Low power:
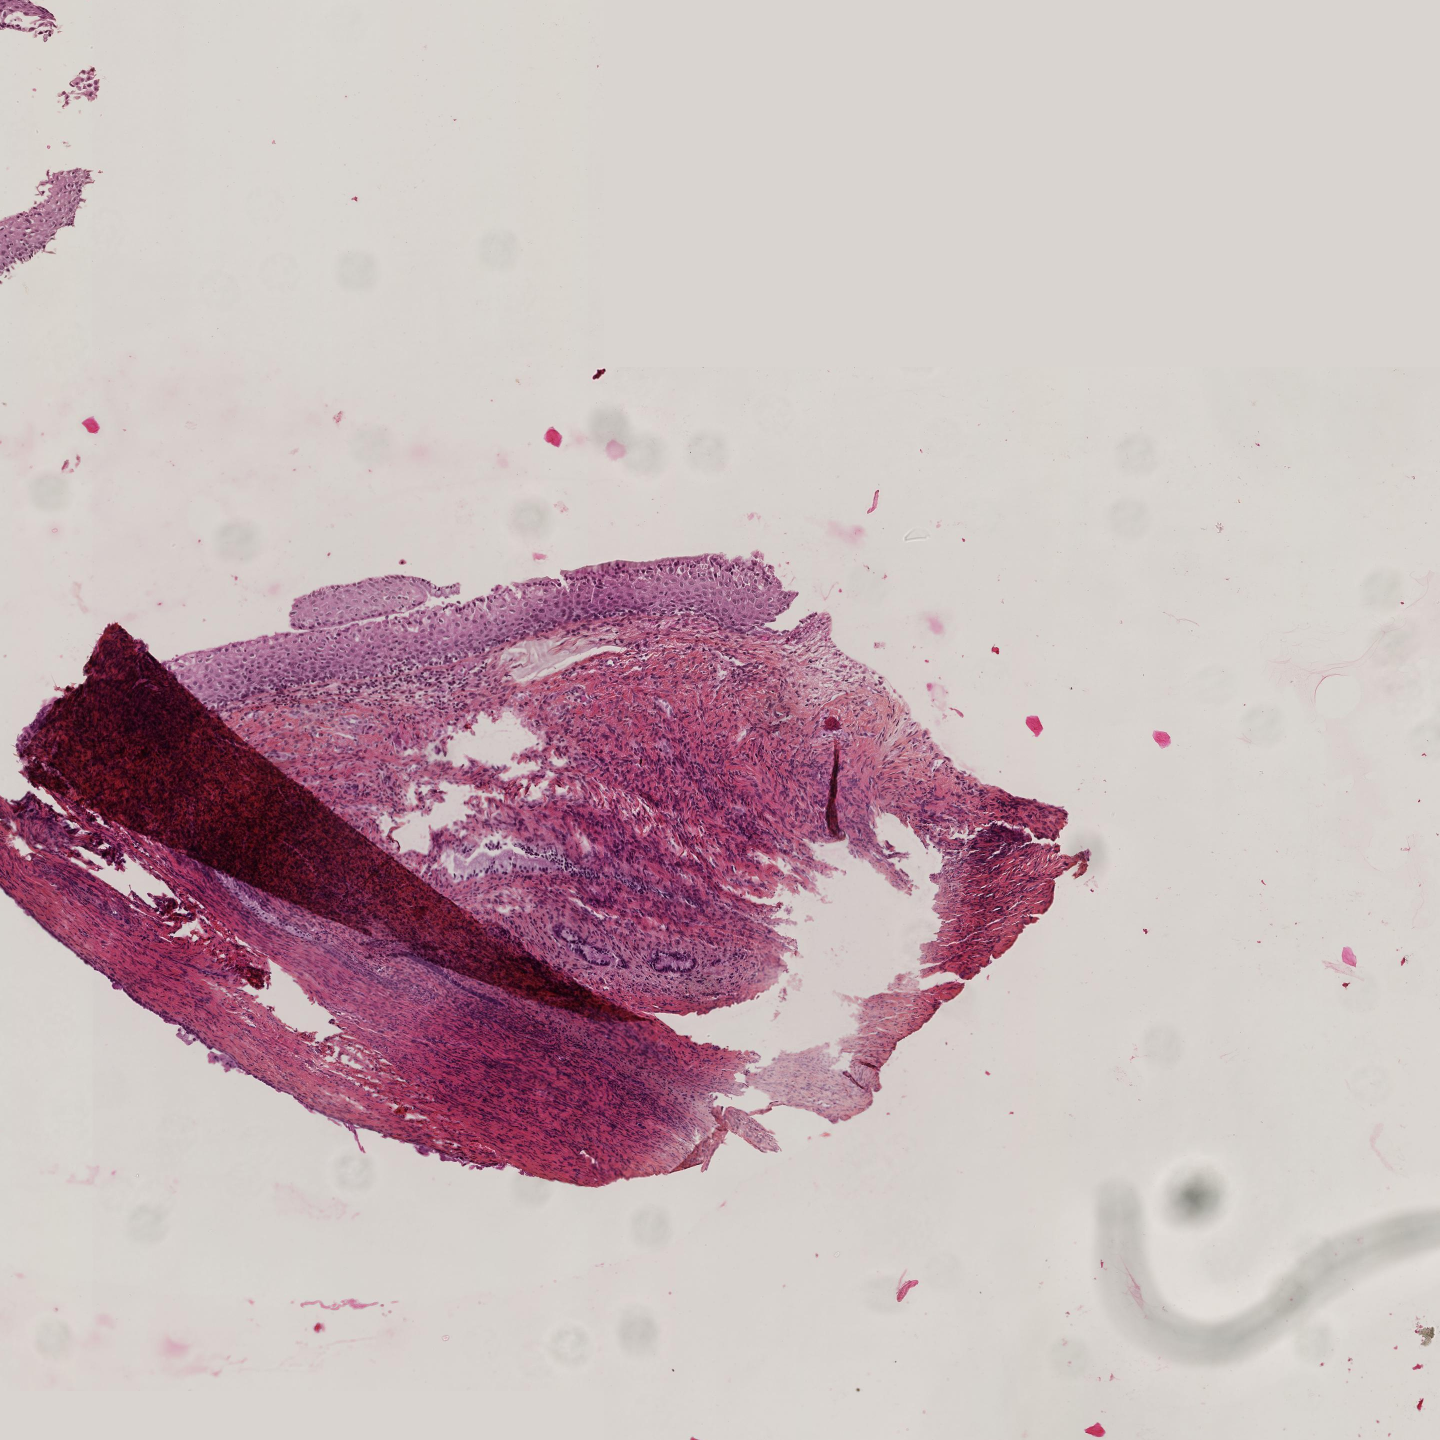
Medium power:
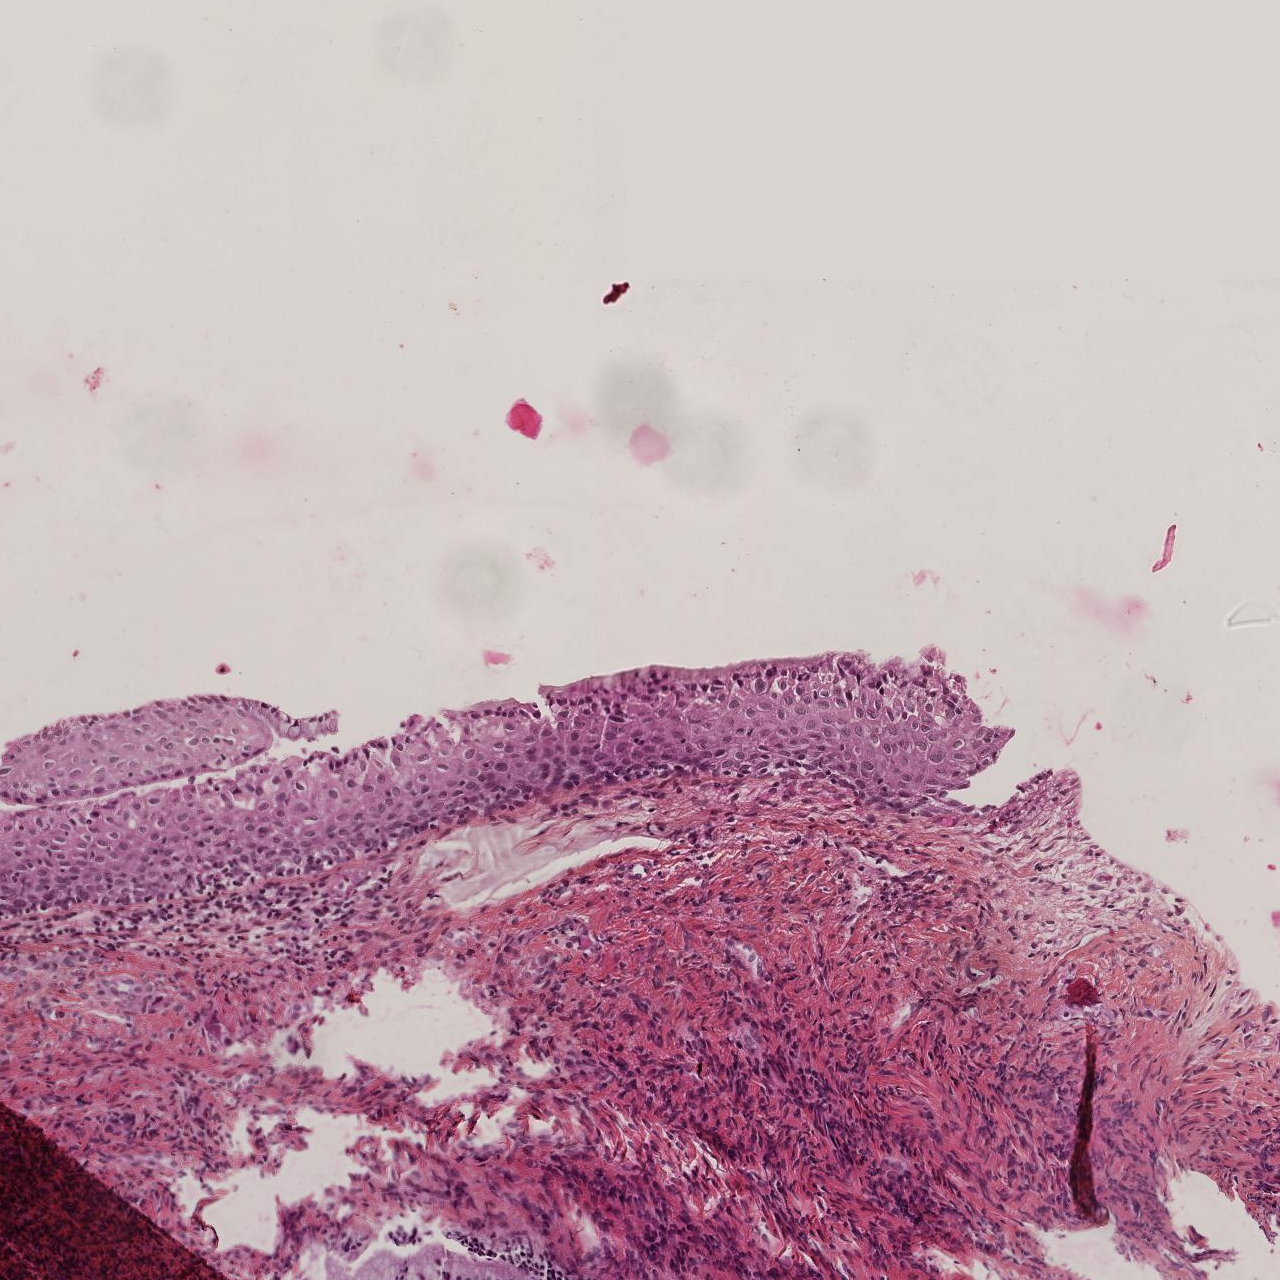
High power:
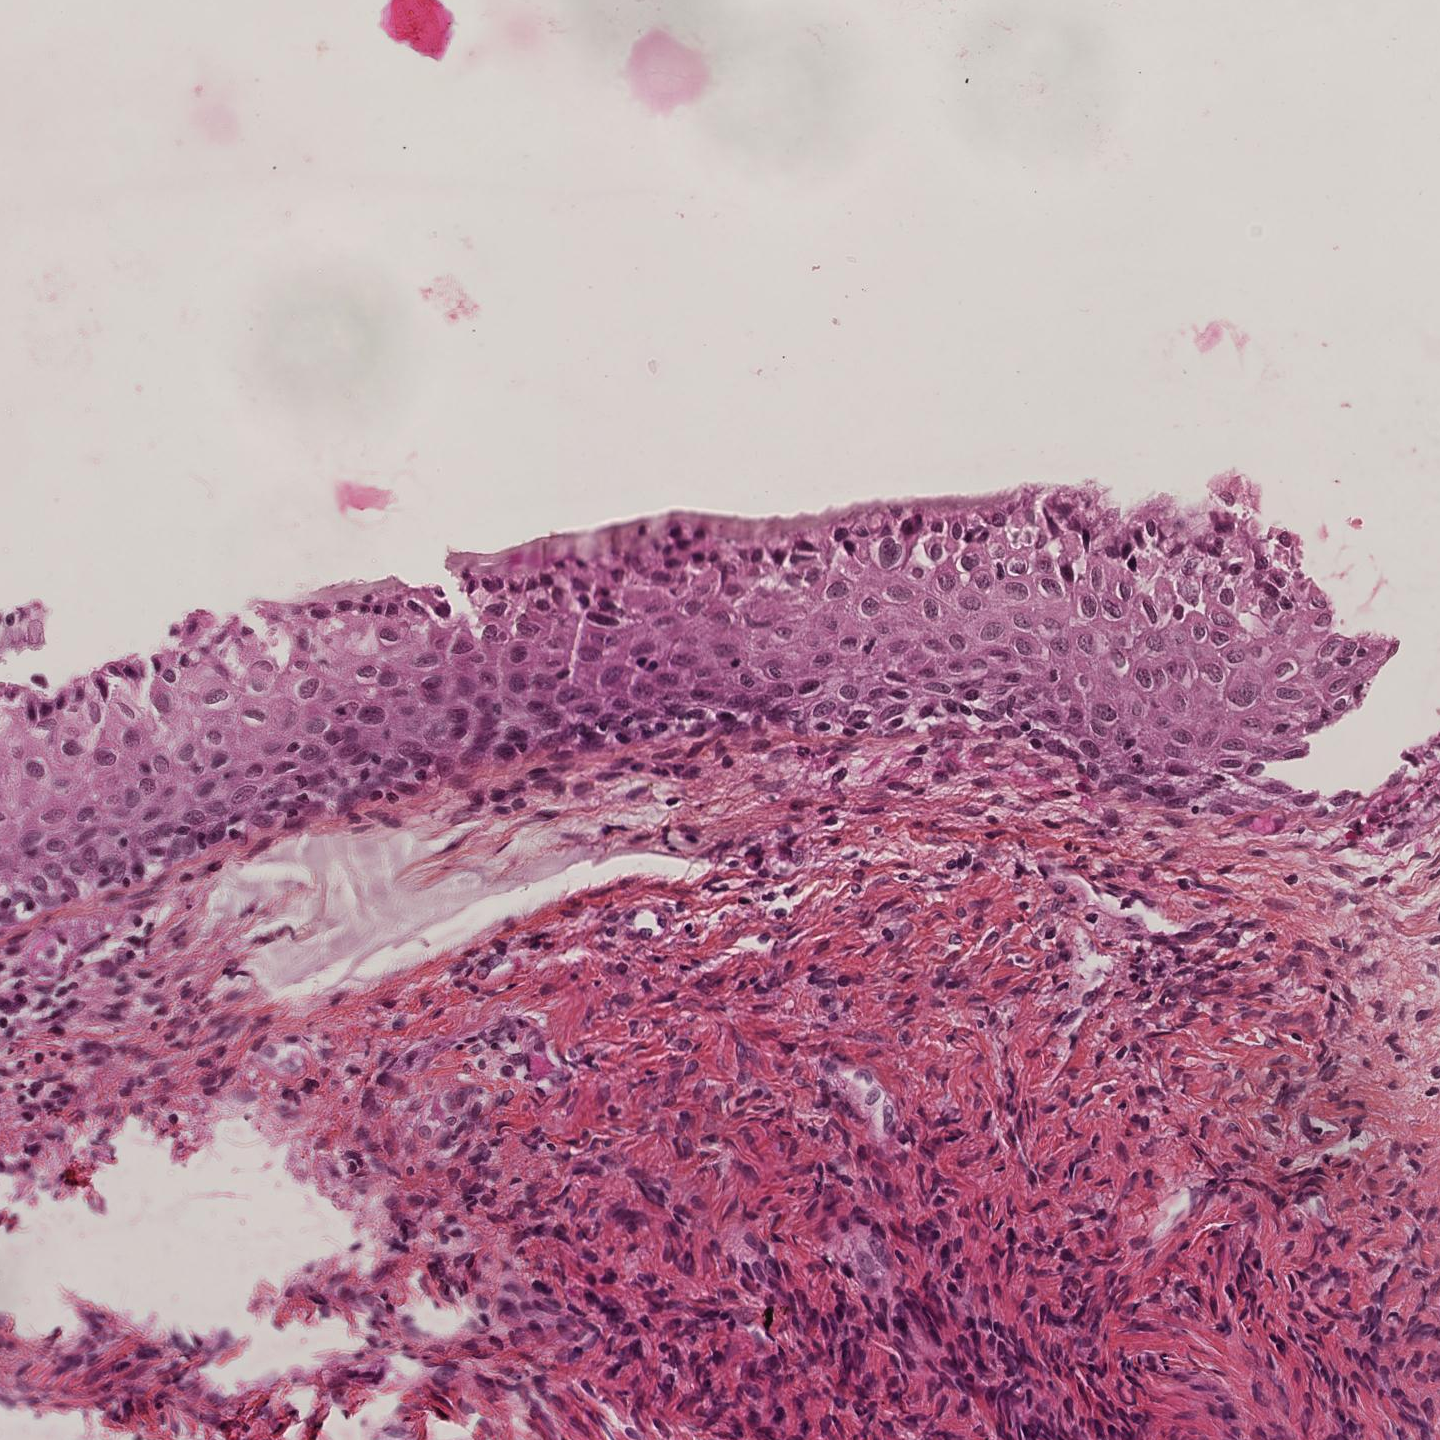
Cervical biopsy.
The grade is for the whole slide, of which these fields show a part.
Most severe finding on the slide: low-grade squamous intraepithelial lesion.